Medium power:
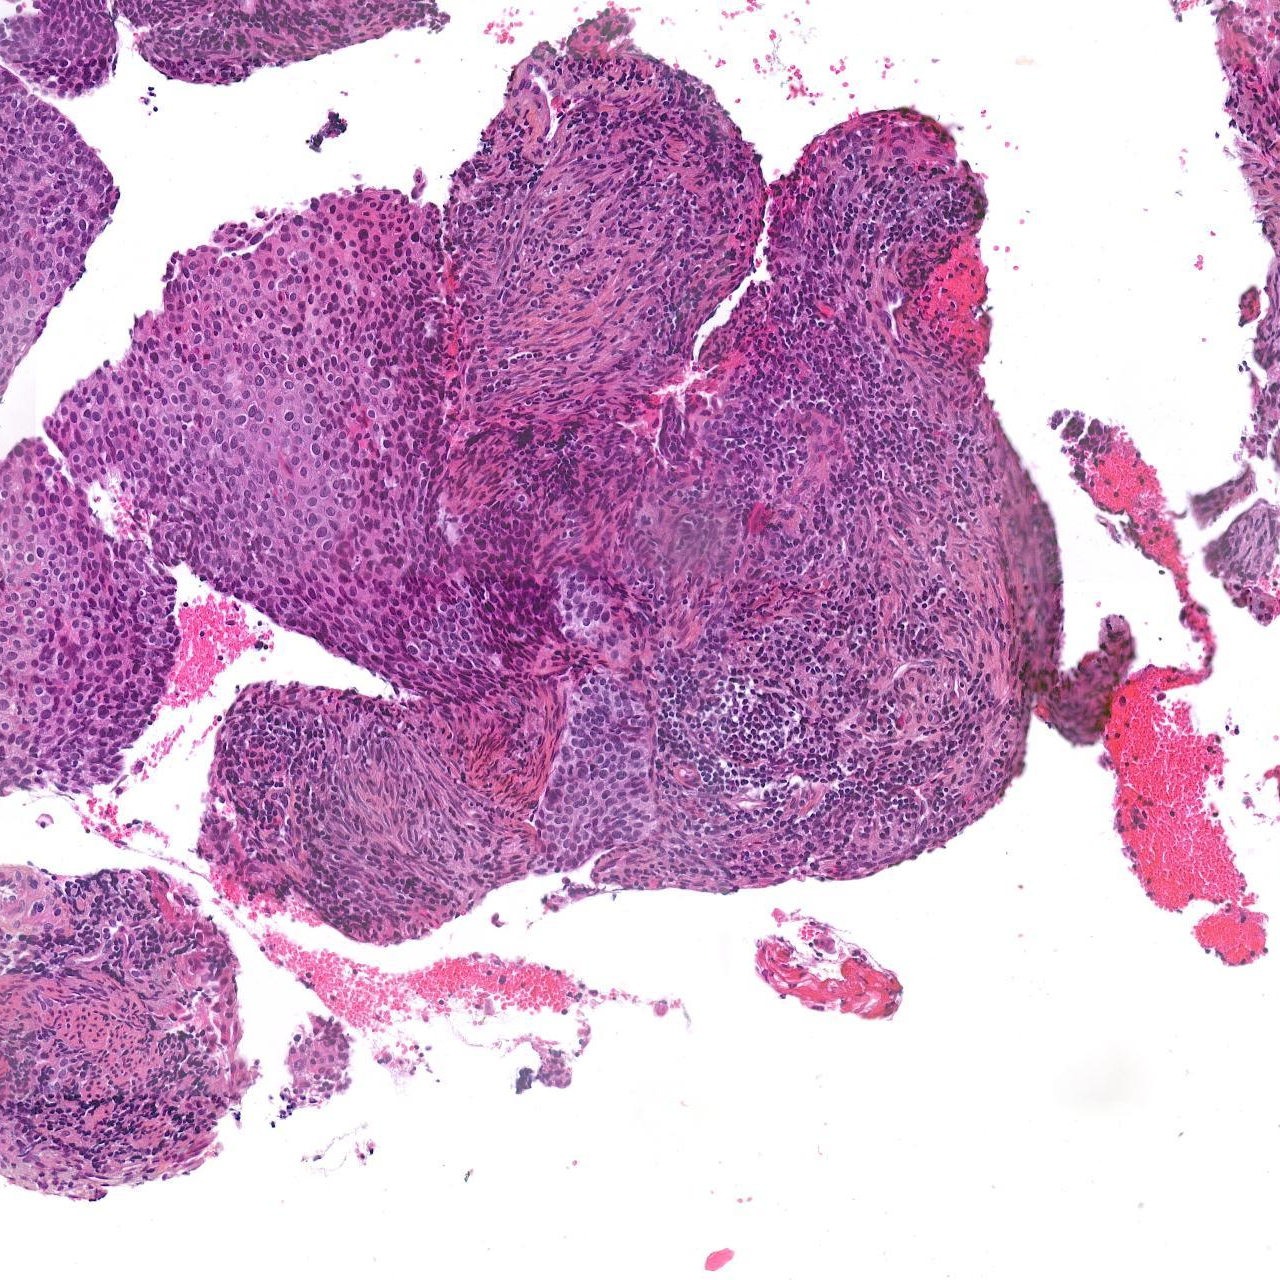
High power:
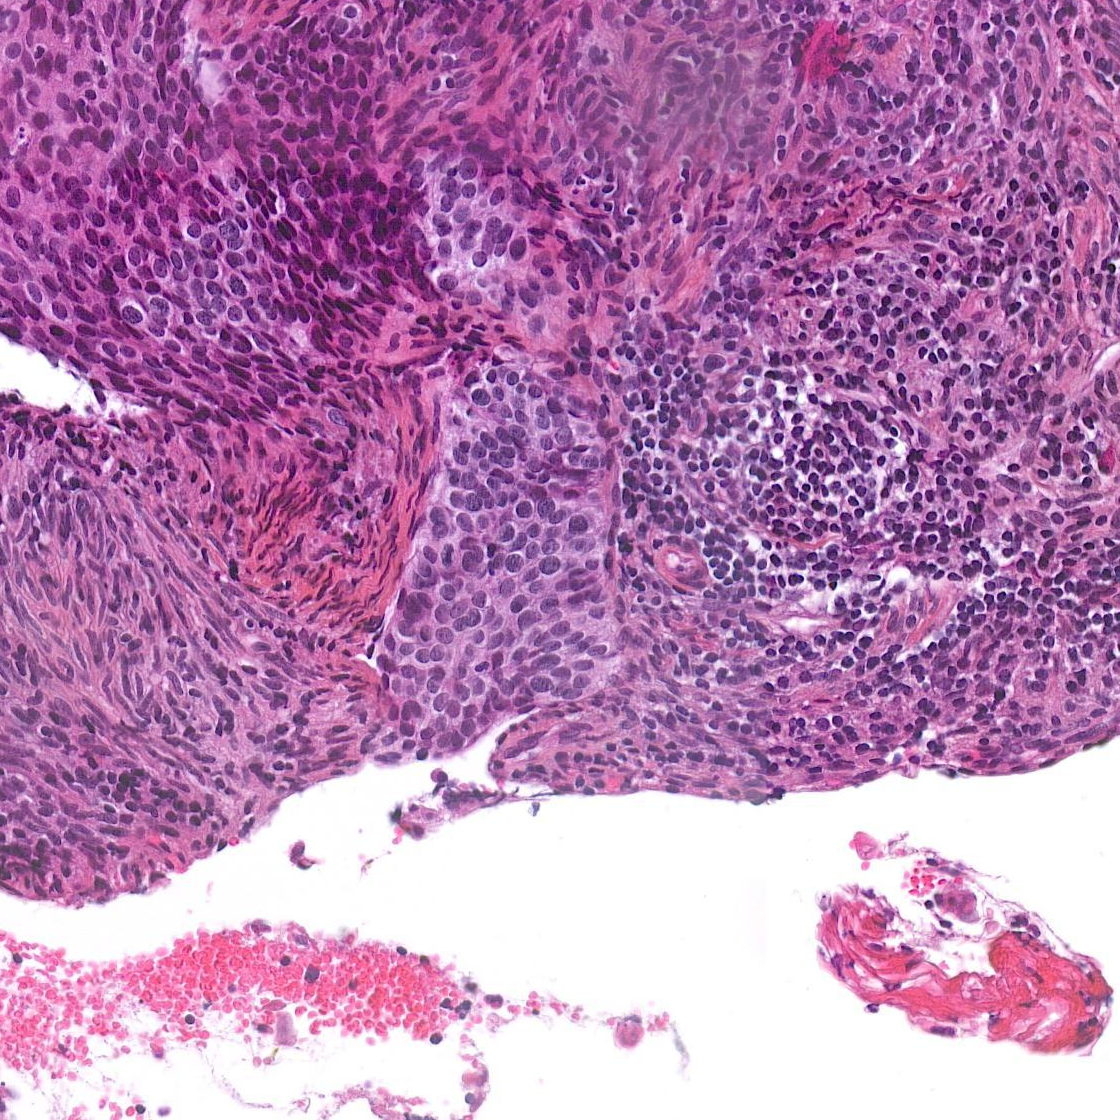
Biopsy of the uterine cervix.
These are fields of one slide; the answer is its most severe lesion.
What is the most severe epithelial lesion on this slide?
Slide grade: invasive squamous carcinoma.